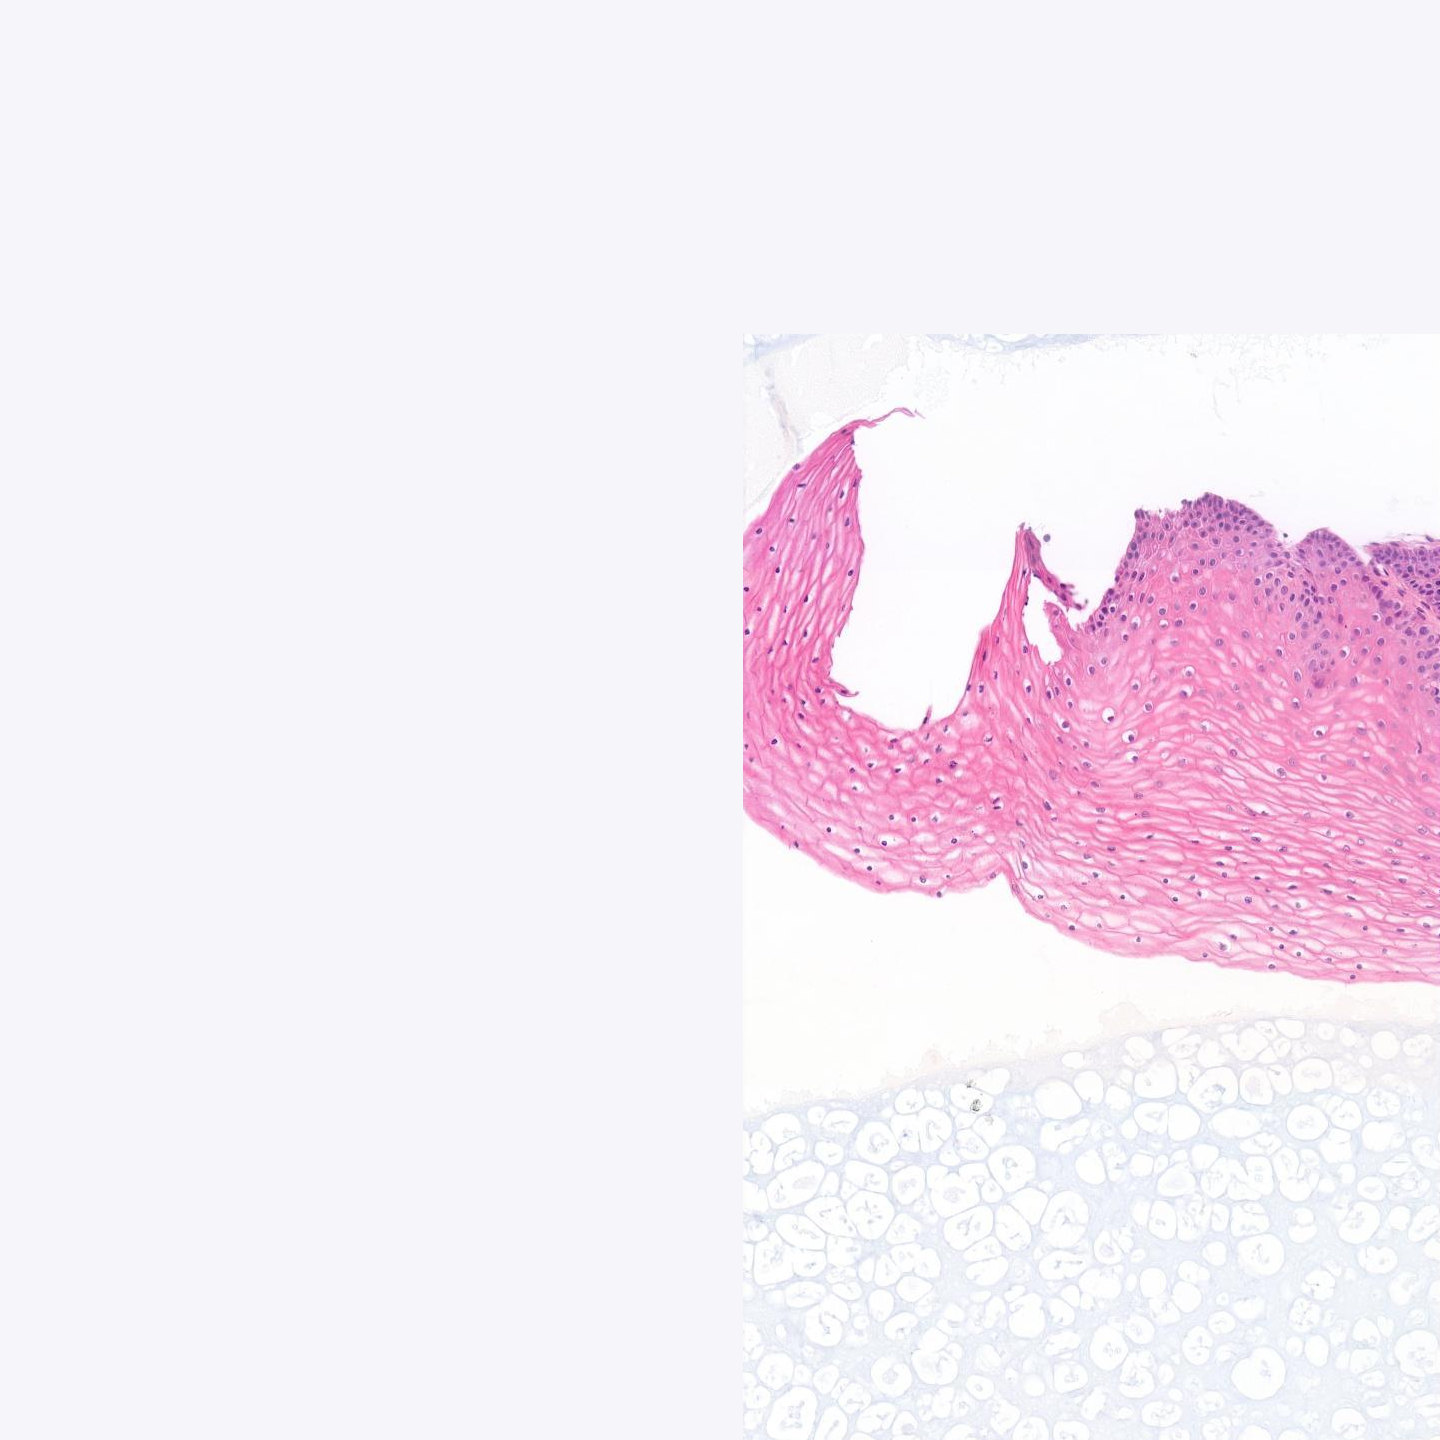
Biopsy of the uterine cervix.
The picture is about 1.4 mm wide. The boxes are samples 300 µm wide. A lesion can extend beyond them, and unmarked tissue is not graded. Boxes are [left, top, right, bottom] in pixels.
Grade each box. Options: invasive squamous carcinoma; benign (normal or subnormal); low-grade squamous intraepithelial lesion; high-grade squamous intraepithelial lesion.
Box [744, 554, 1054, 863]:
Benign (normal or subnormal).
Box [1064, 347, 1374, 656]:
Benign (normal or subnormal).